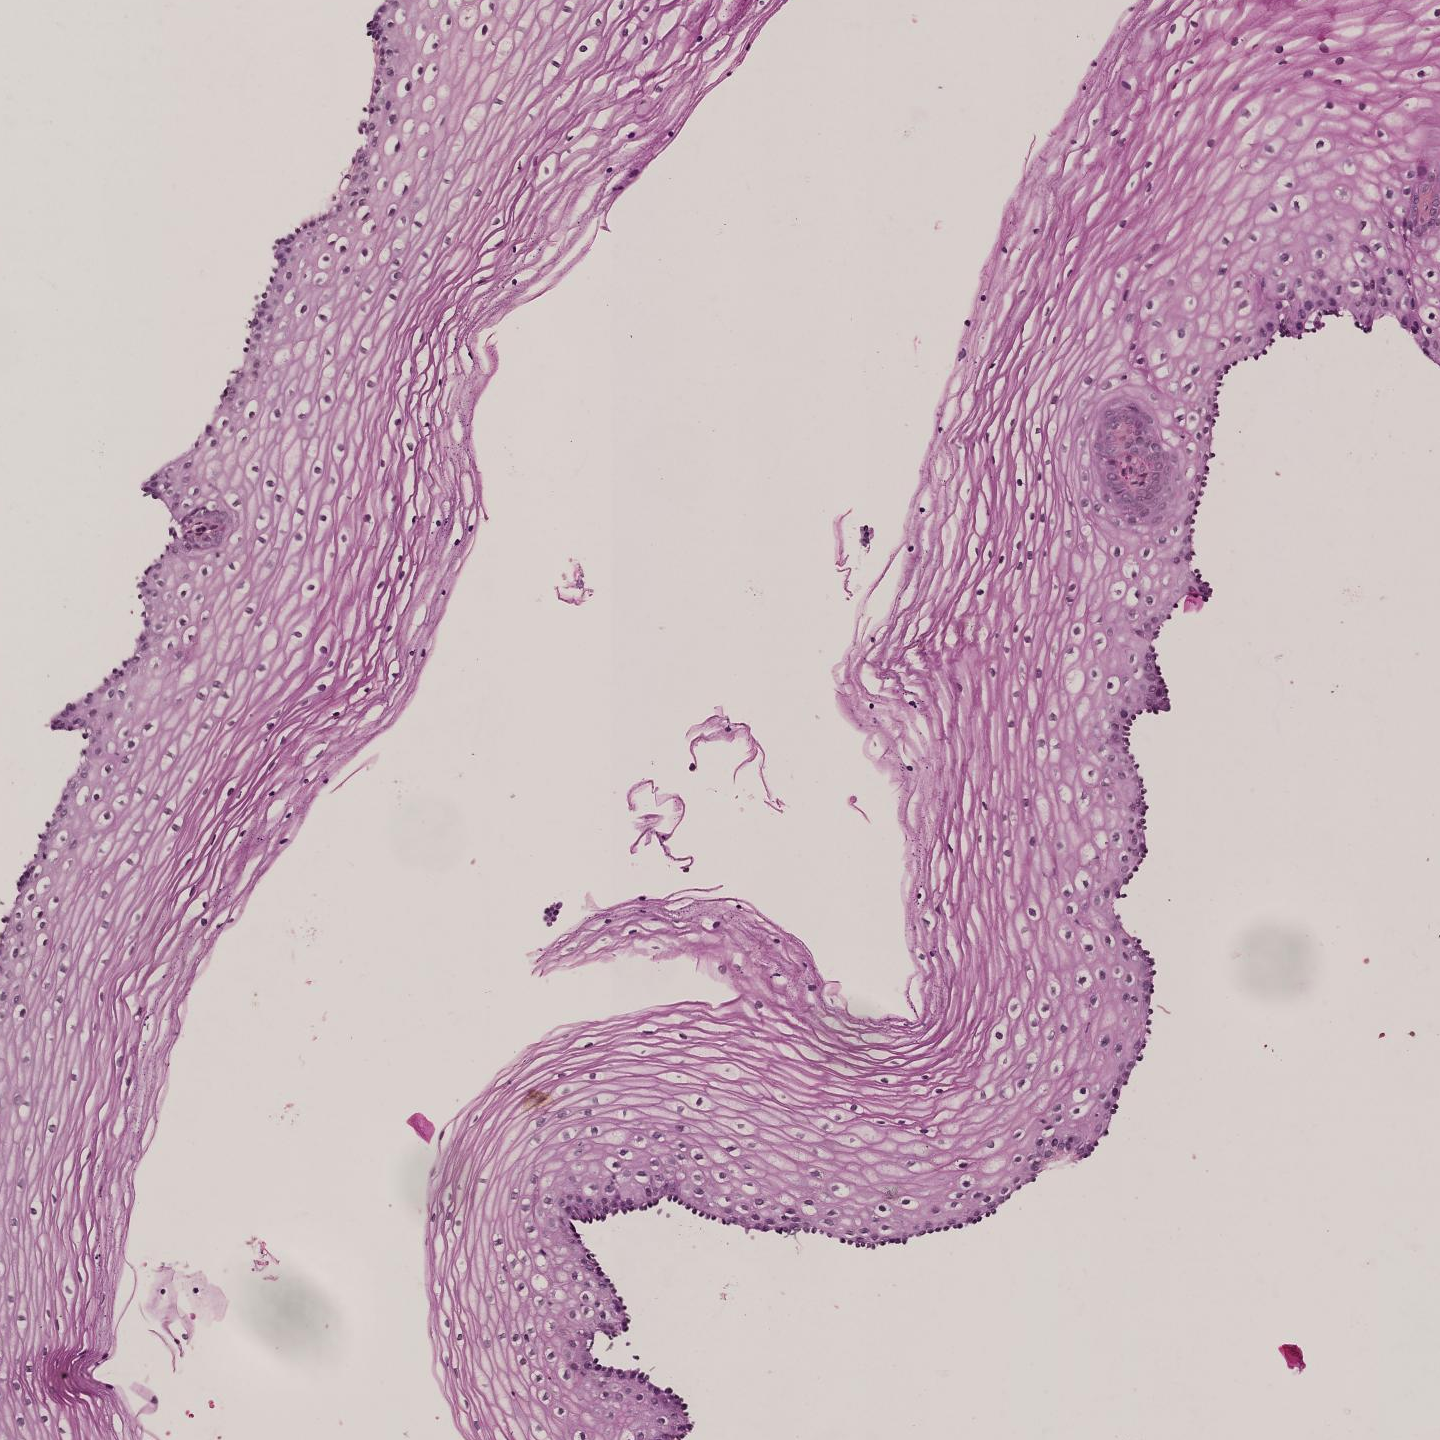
Biopsy of the uterine cervix.
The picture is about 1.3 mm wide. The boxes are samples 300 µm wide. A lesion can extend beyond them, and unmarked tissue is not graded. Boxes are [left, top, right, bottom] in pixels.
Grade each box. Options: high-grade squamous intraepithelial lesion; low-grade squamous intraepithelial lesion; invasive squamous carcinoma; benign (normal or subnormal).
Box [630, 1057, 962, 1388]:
Benign (normal or subnormal).
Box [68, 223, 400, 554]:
Benign (normal or subnormal).
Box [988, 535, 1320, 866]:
Benign (normal or subnormal).